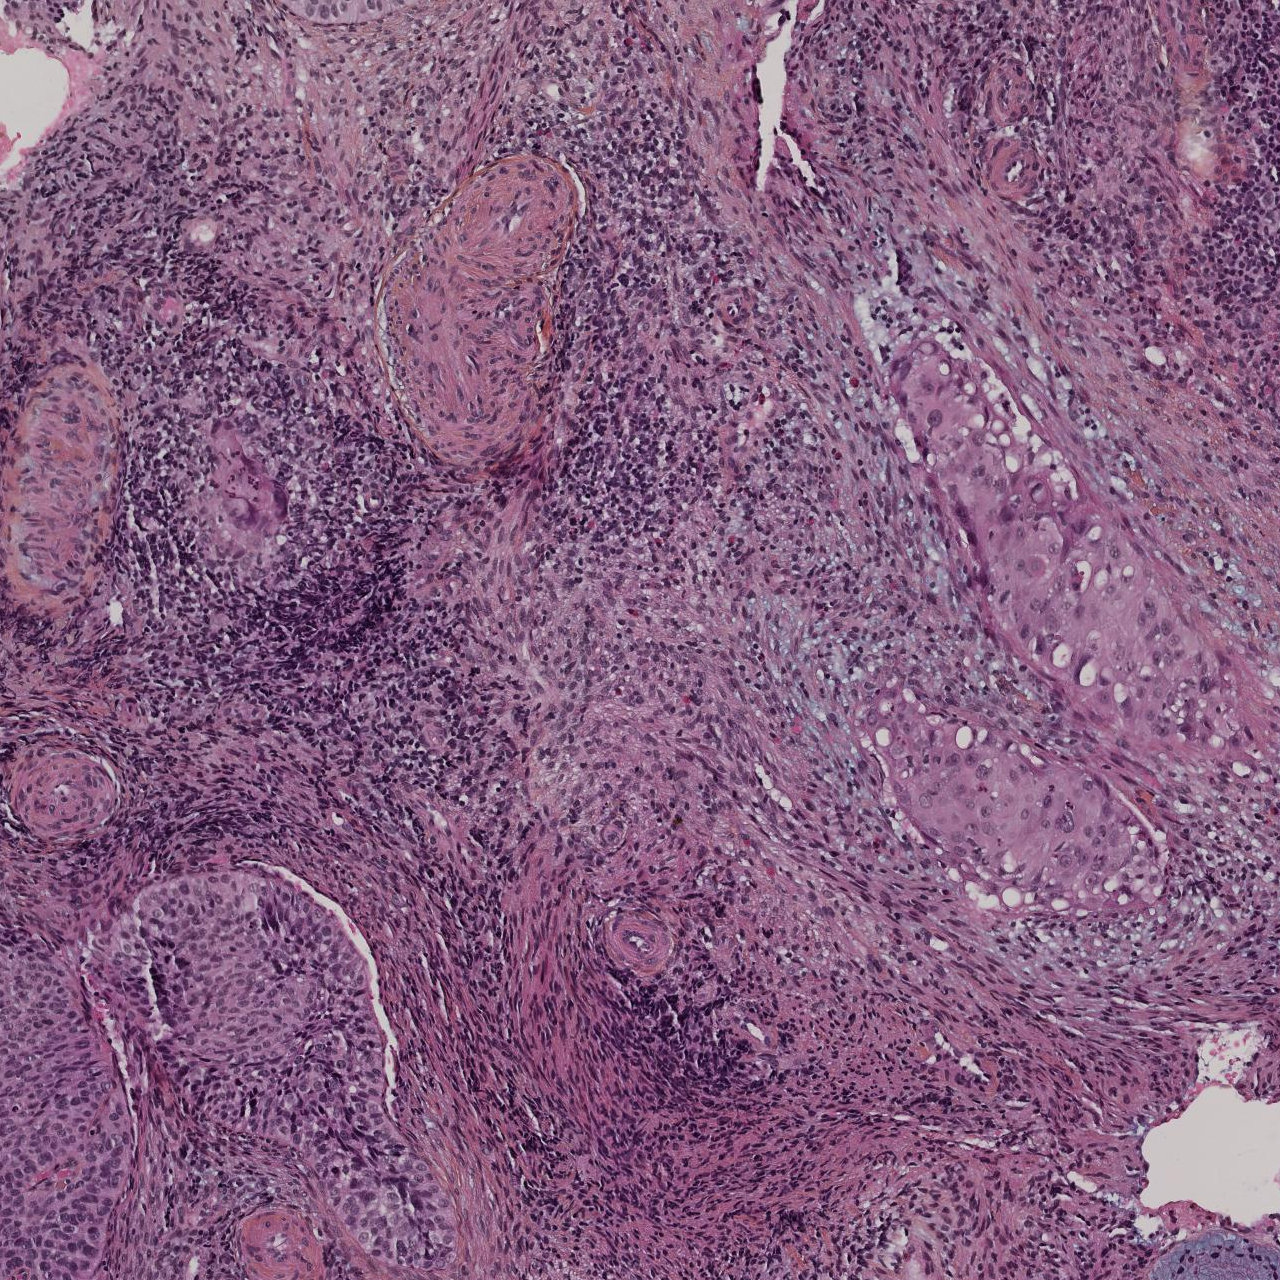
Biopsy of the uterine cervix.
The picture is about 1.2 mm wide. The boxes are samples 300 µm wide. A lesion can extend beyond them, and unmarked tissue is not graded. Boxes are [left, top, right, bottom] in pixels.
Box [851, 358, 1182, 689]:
Invasive squamous carcinoma.
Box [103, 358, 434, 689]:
Invasive squamous carcinoma.
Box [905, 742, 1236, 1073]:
Invasive squamous carcinoma.